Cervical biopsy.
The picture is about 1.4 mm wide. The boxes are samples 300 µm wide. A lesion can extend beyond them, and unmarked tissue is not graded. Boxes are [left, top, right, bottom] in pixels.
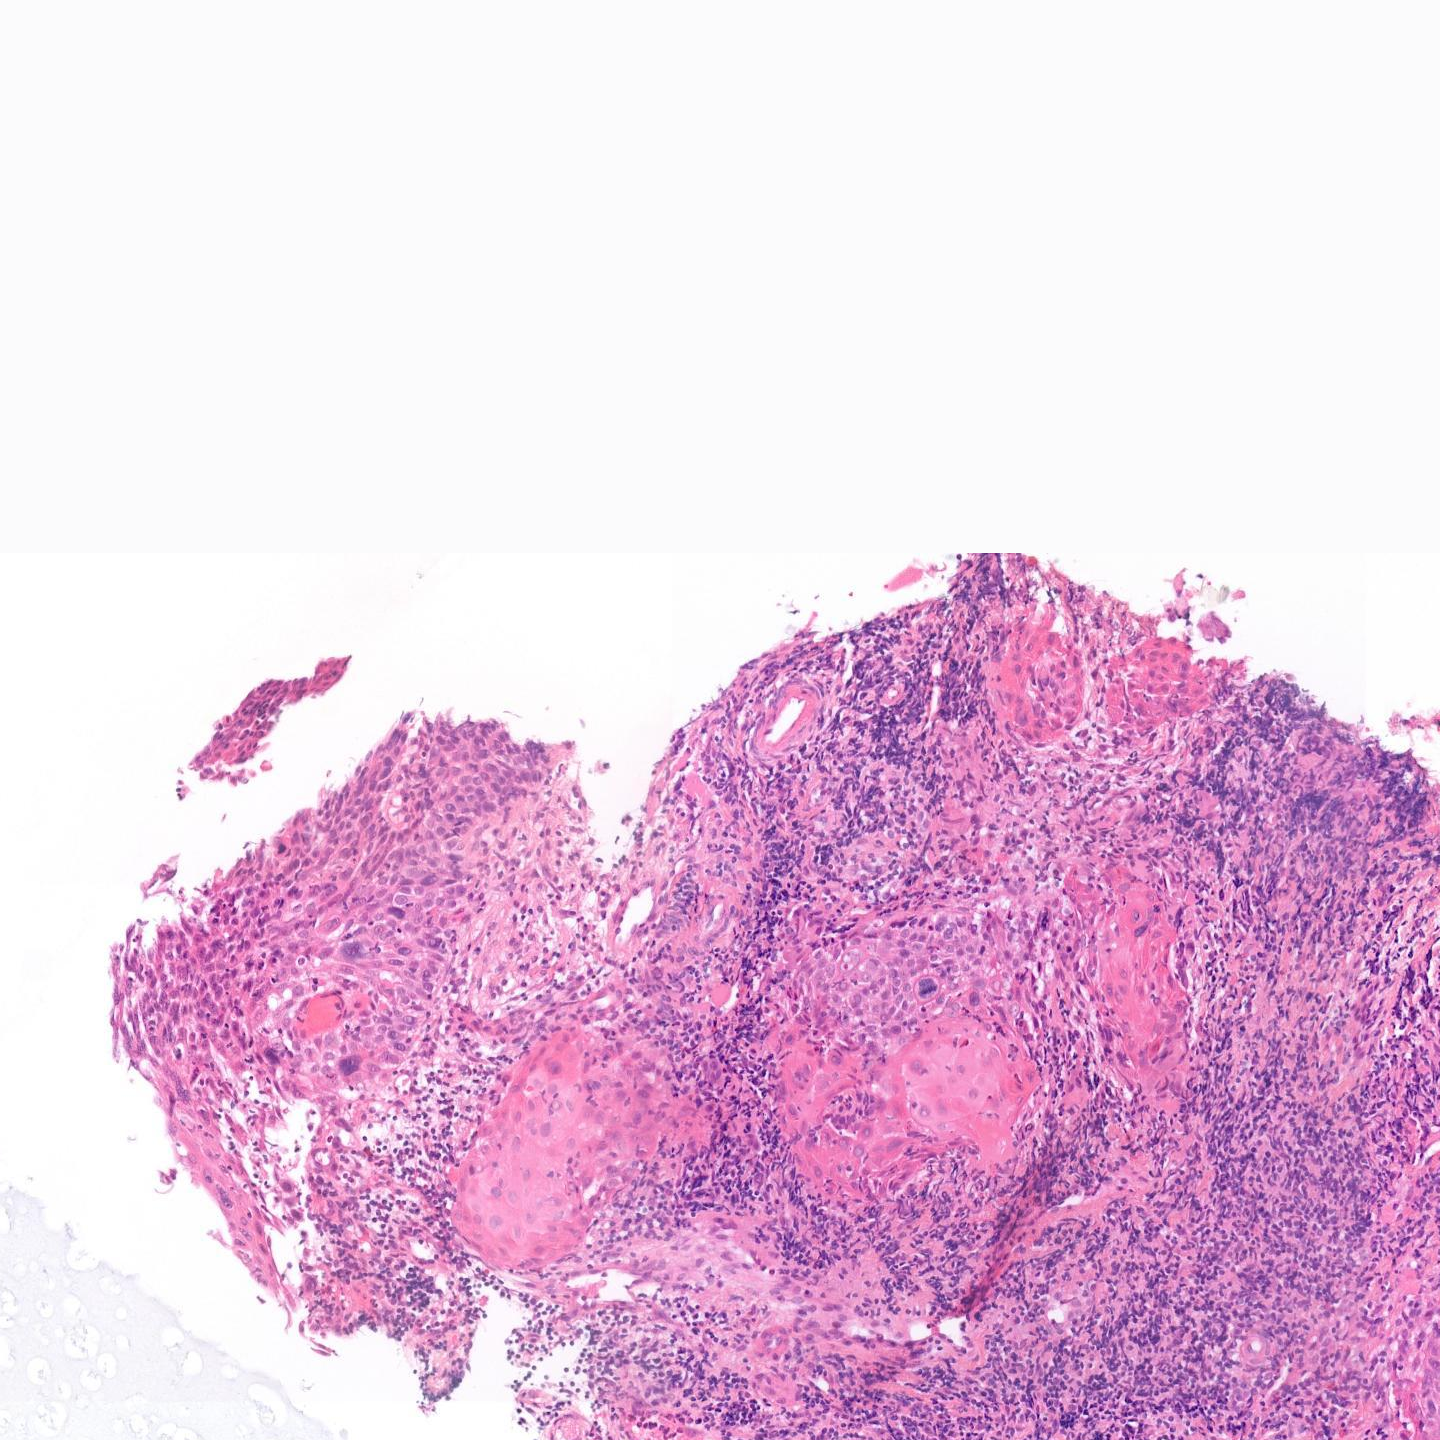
Invasive squamous carcinoma: [910, 718, 1219, 1028]; [765, 1029, 1074, 1339]